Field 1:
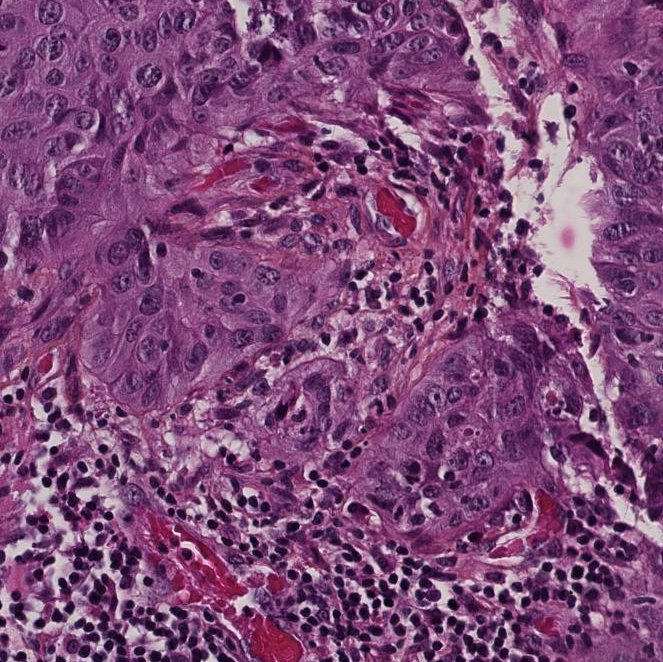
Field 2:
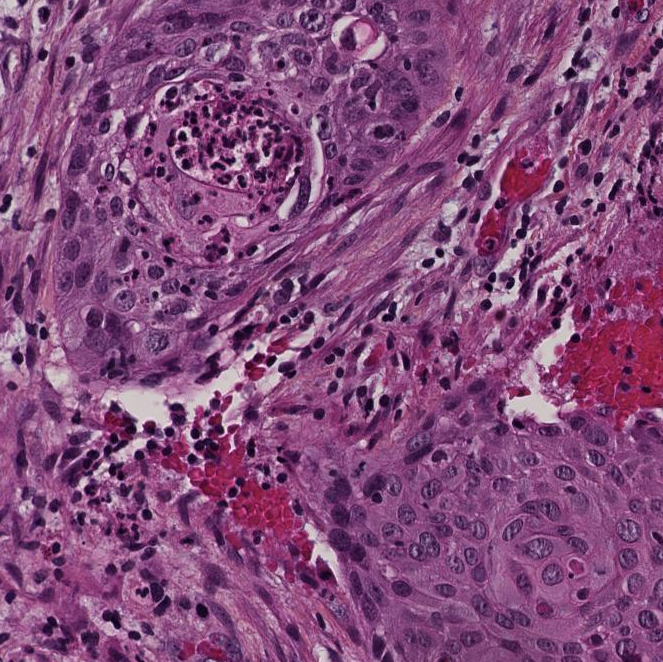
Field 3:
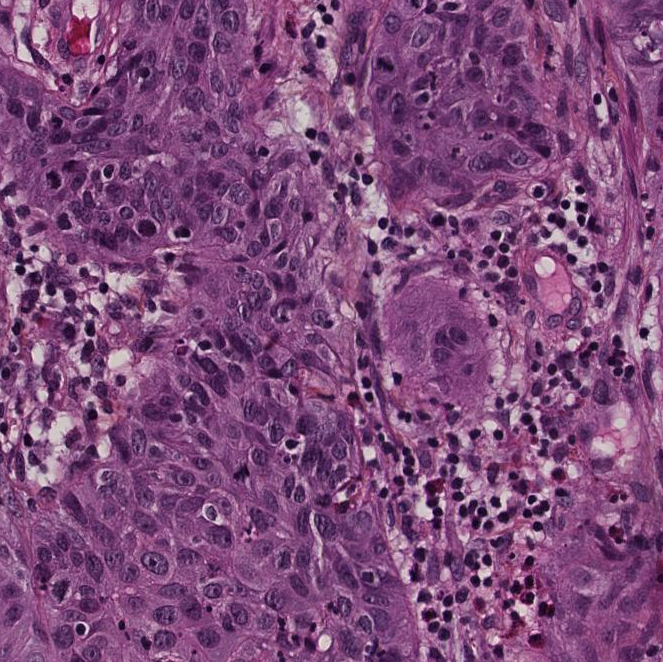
Cervical biopsy.
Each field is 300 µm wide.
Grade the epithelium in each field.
Field 1: invasive squamous carcinoma.
Field 2: invasive squamous carcinoma.
Field 3: invasive squamous carcinoma.